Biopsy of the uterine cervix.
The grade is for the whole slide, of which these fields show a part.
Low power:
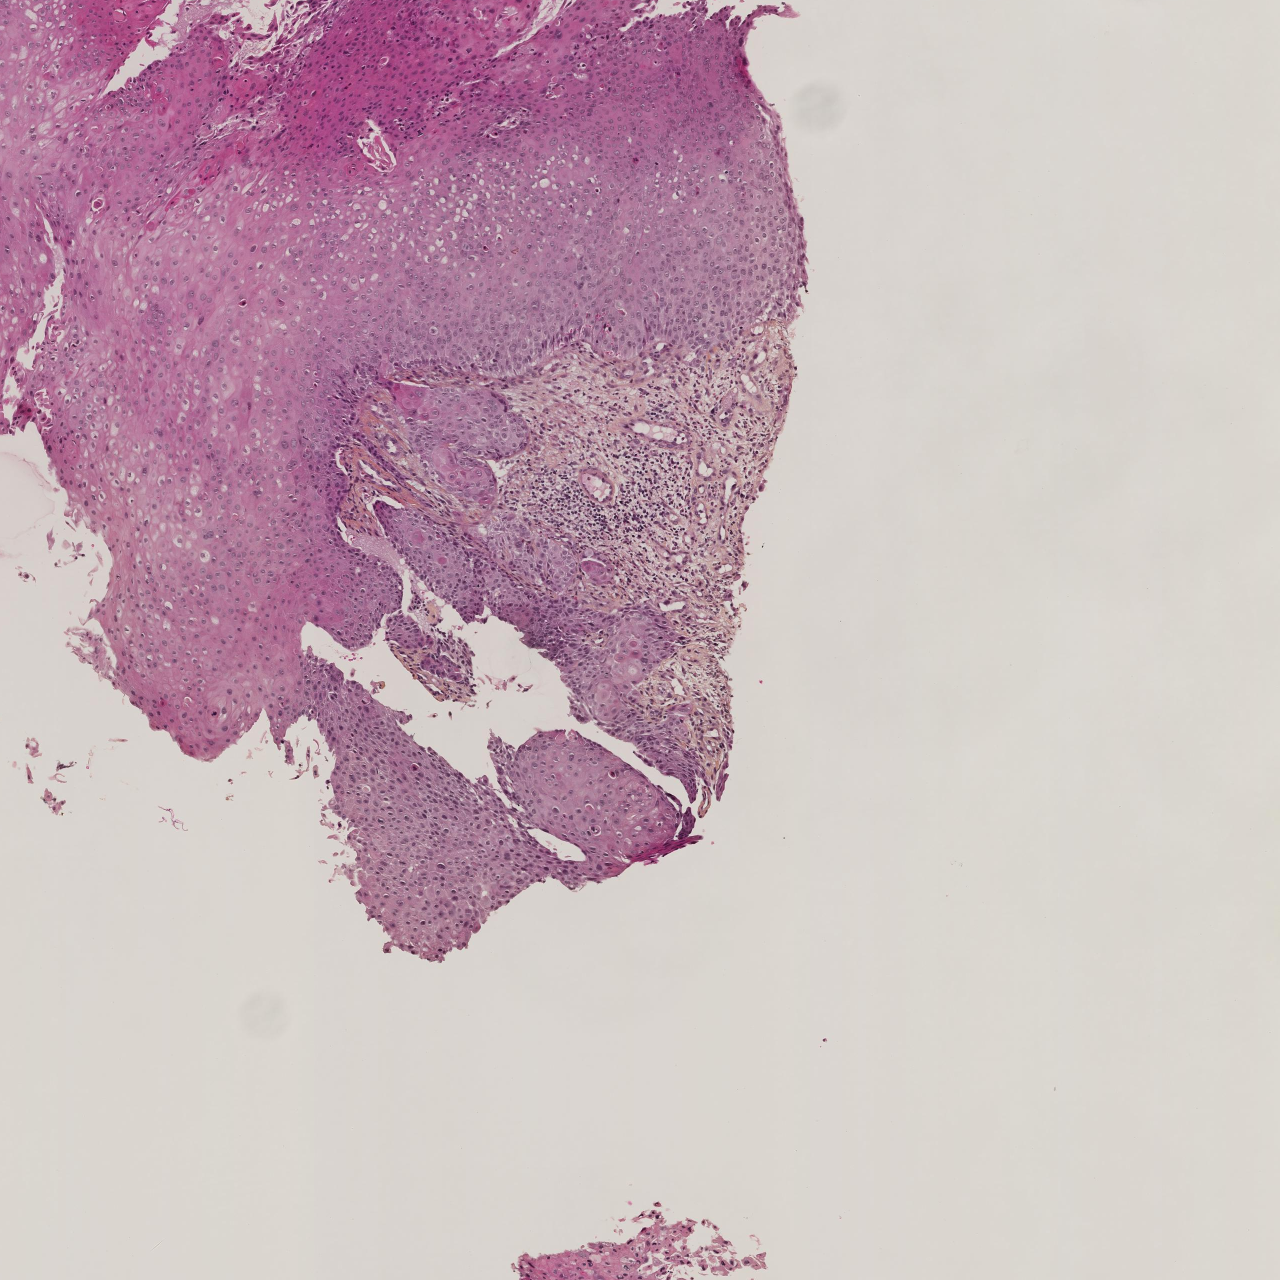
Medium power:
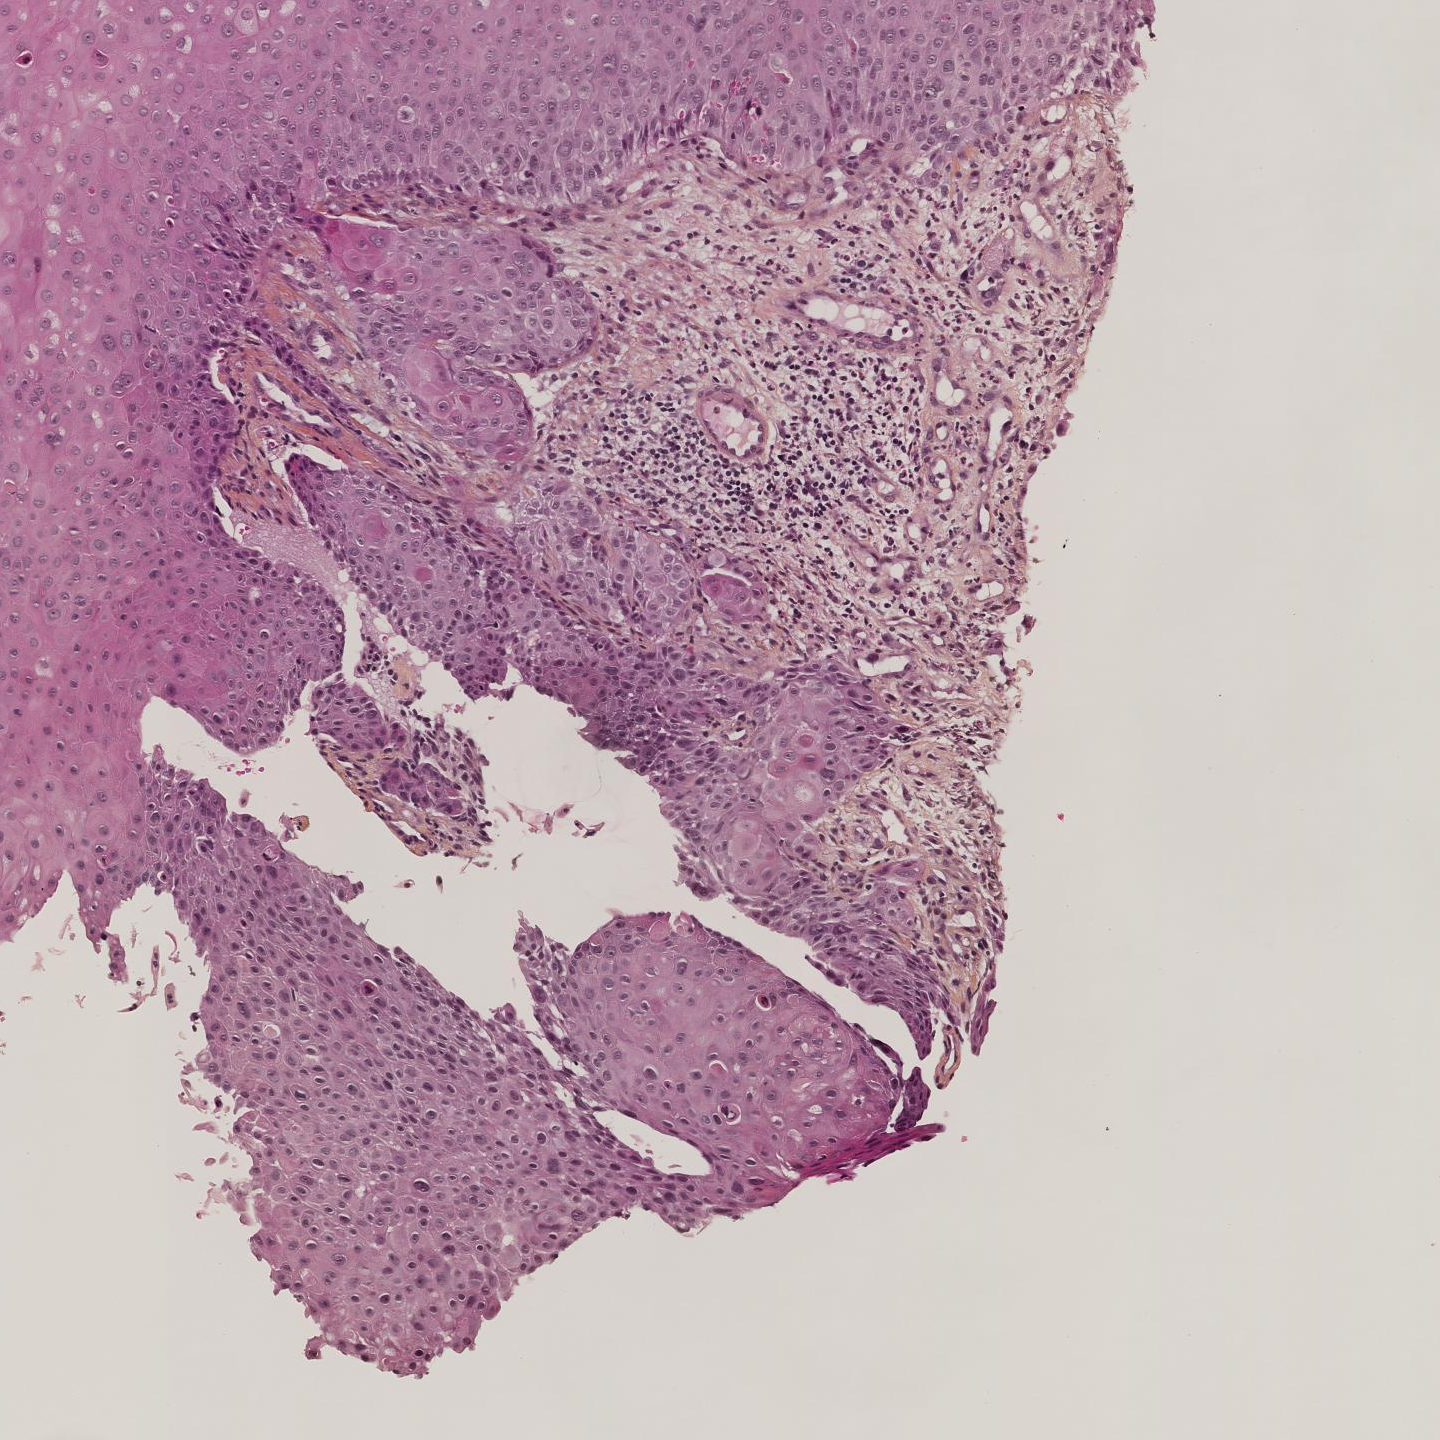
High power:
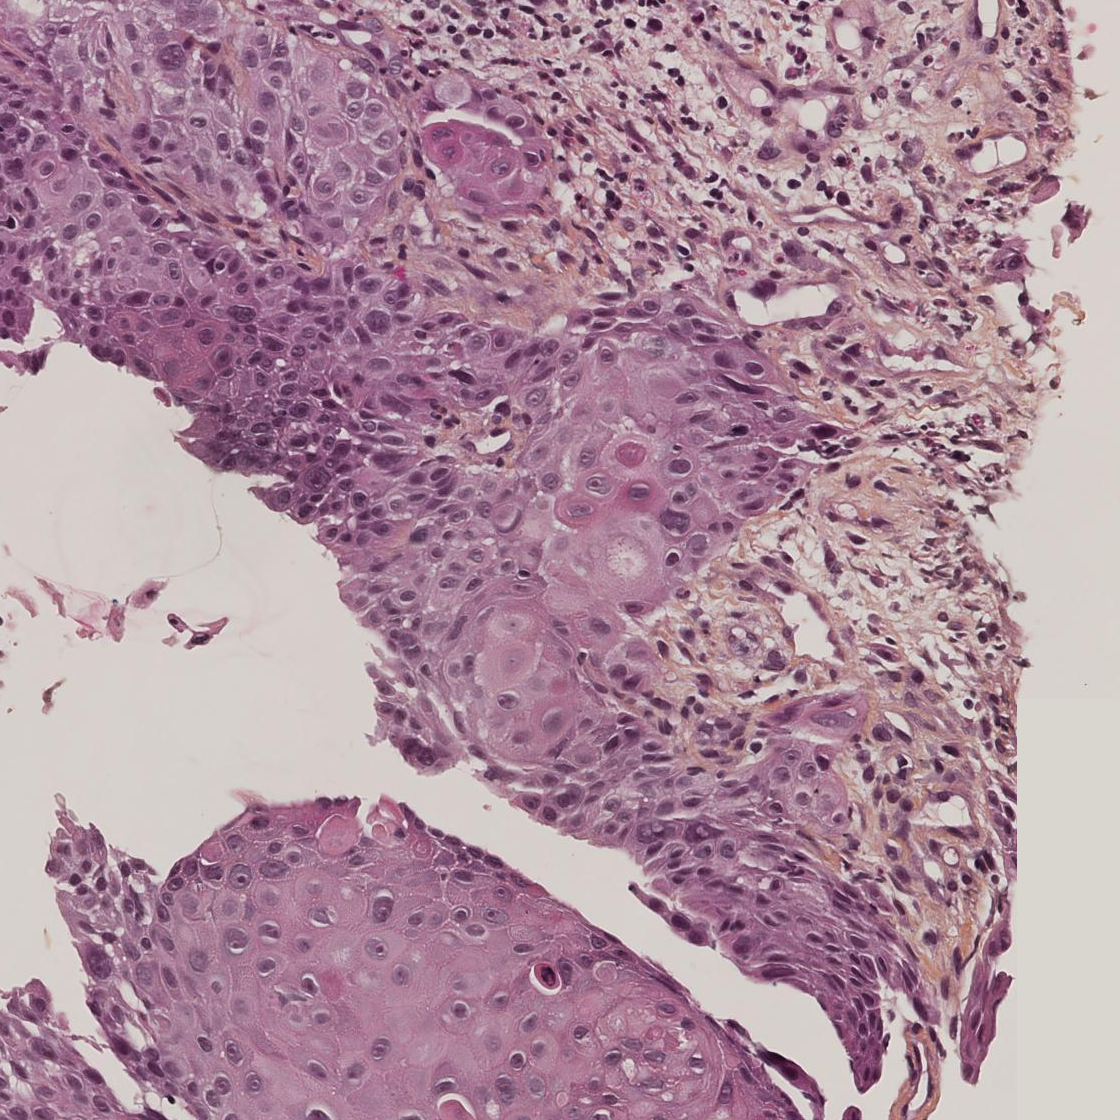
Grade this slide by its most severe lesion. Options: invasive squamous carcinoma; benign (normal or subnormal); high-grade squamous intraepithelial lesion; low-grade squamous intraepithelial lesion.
Invasive squamous carcinoma.